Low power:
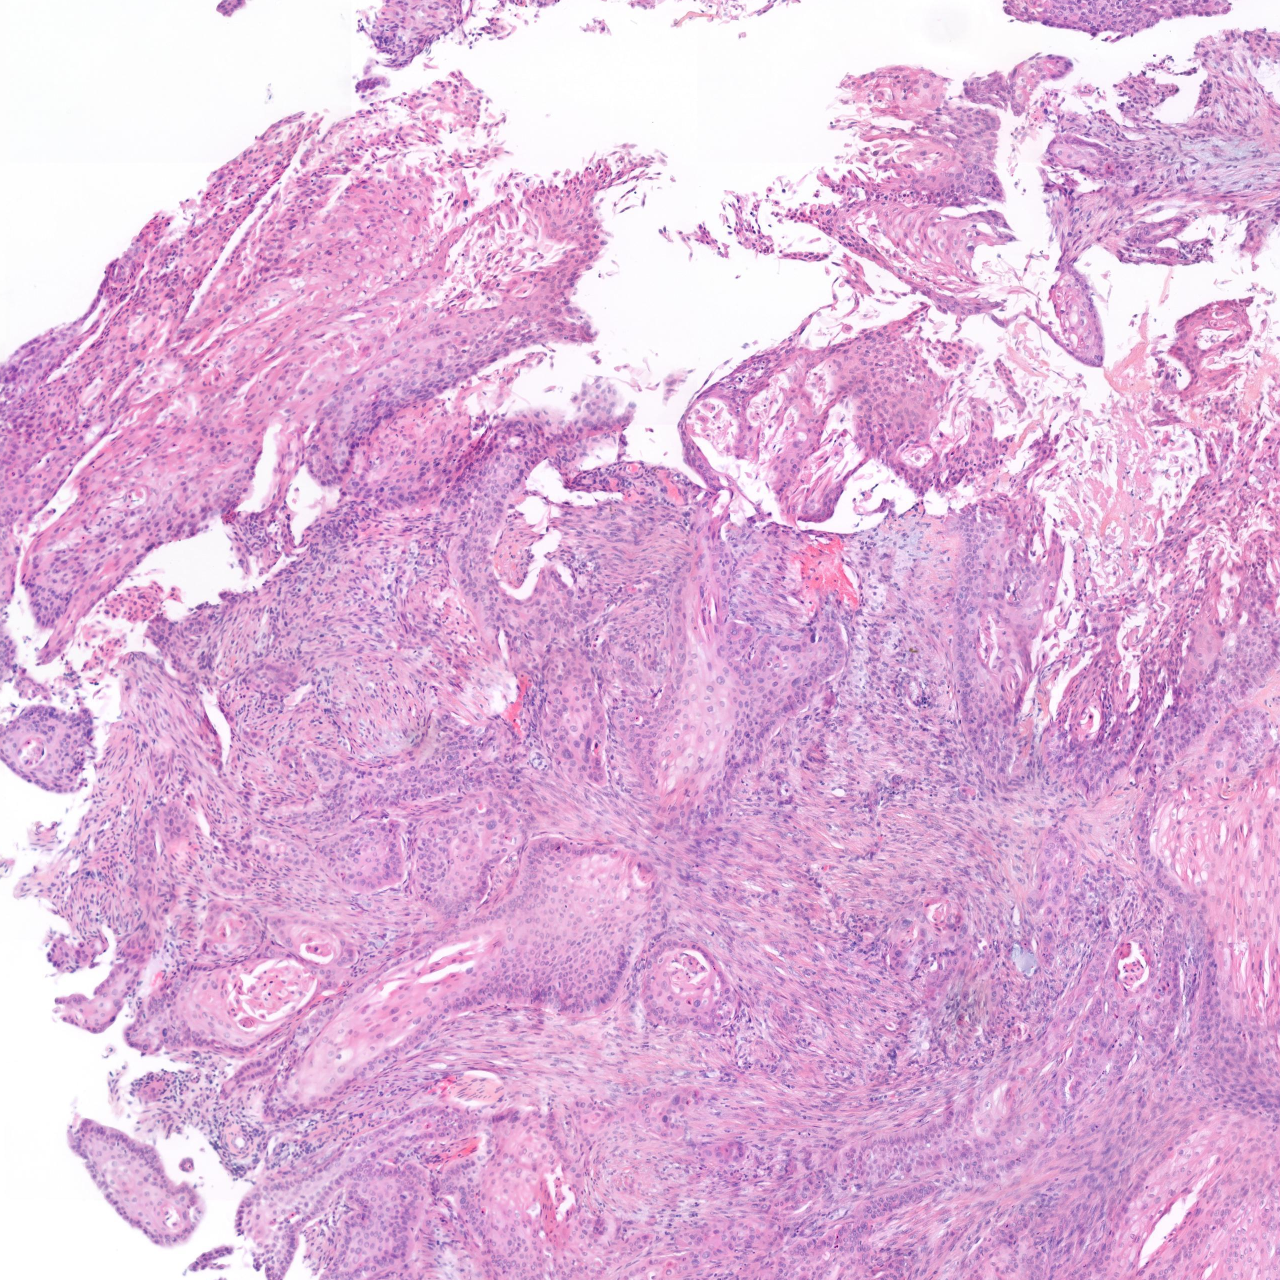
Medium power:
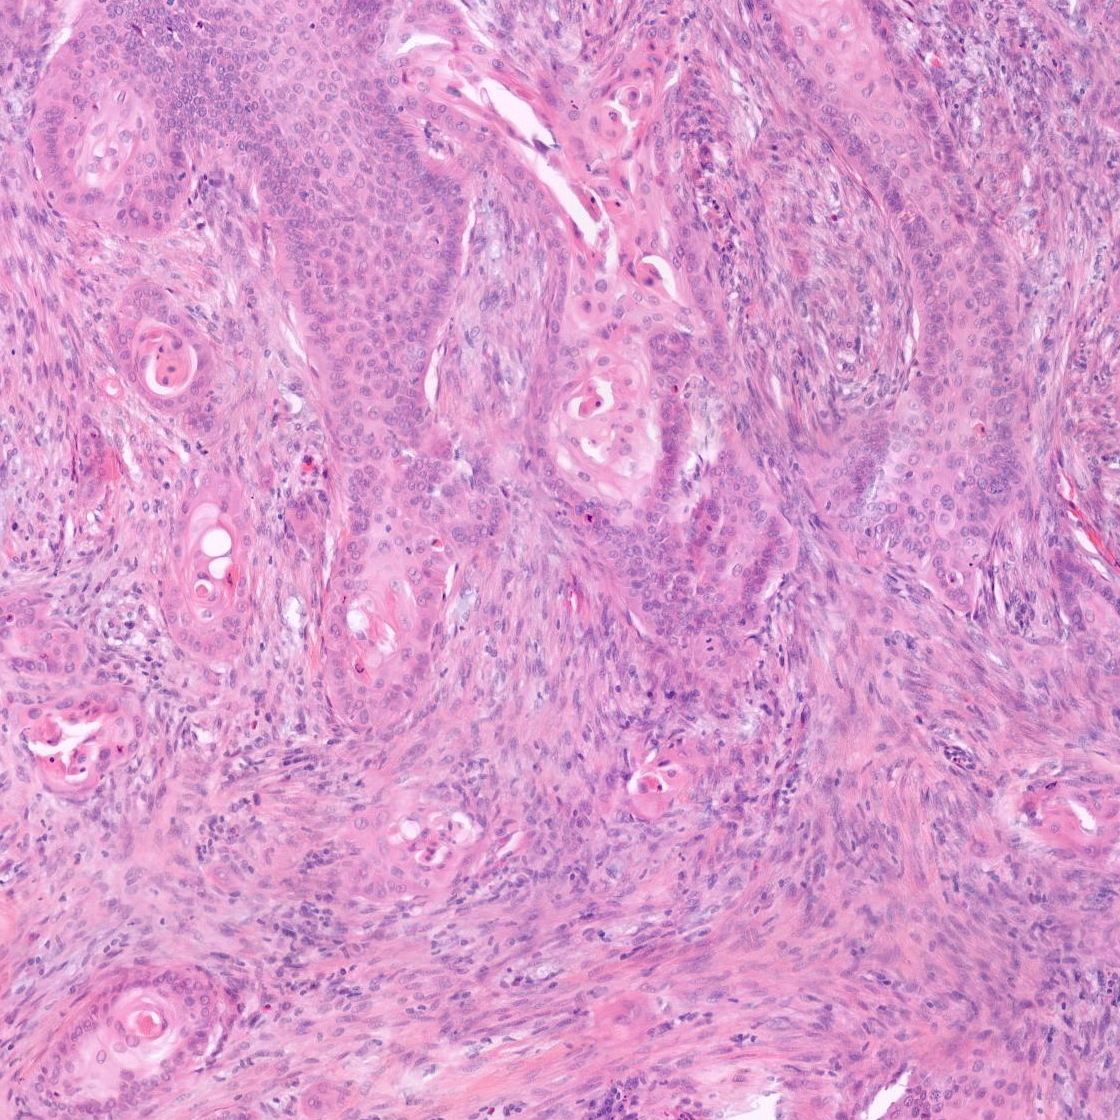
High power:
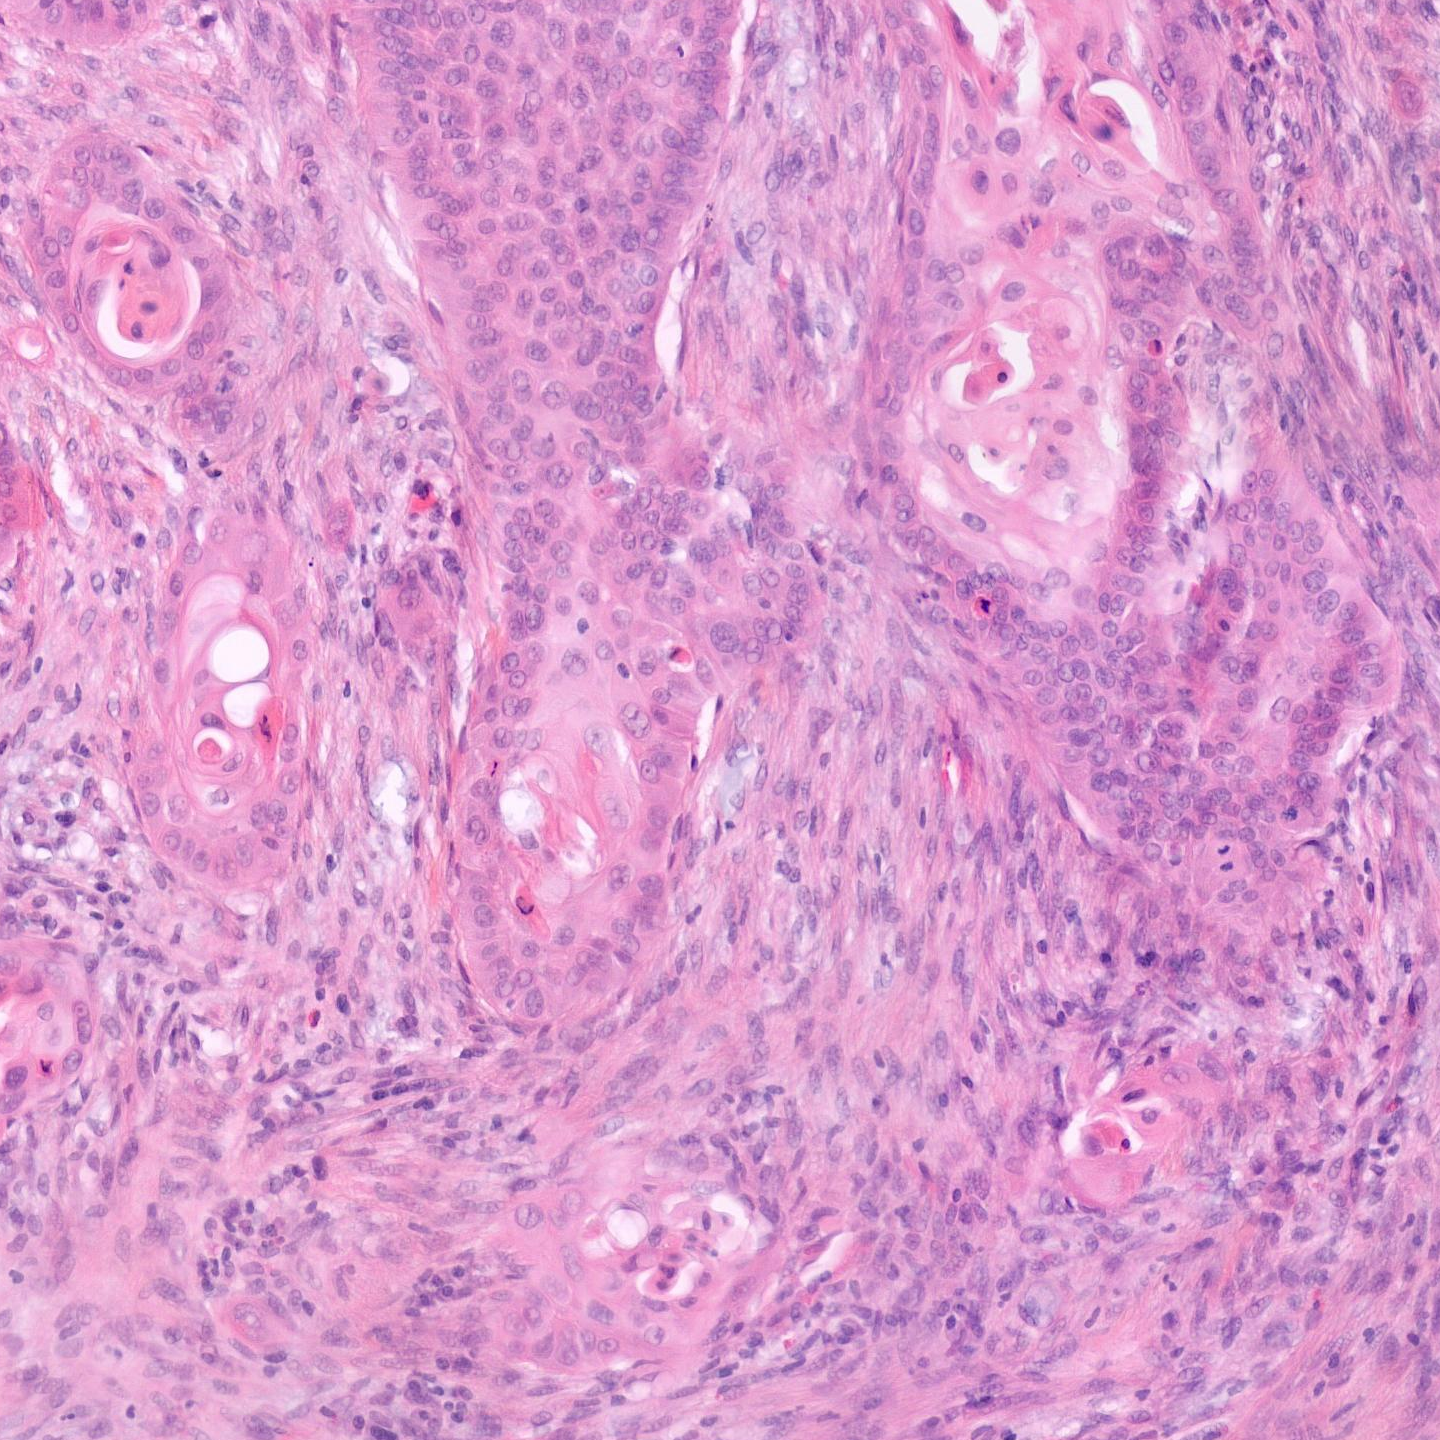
Biopsy of the uterine cervix.
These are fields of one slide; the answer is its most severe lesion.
Slide grade: invasive cancer (squamous carcinoma).